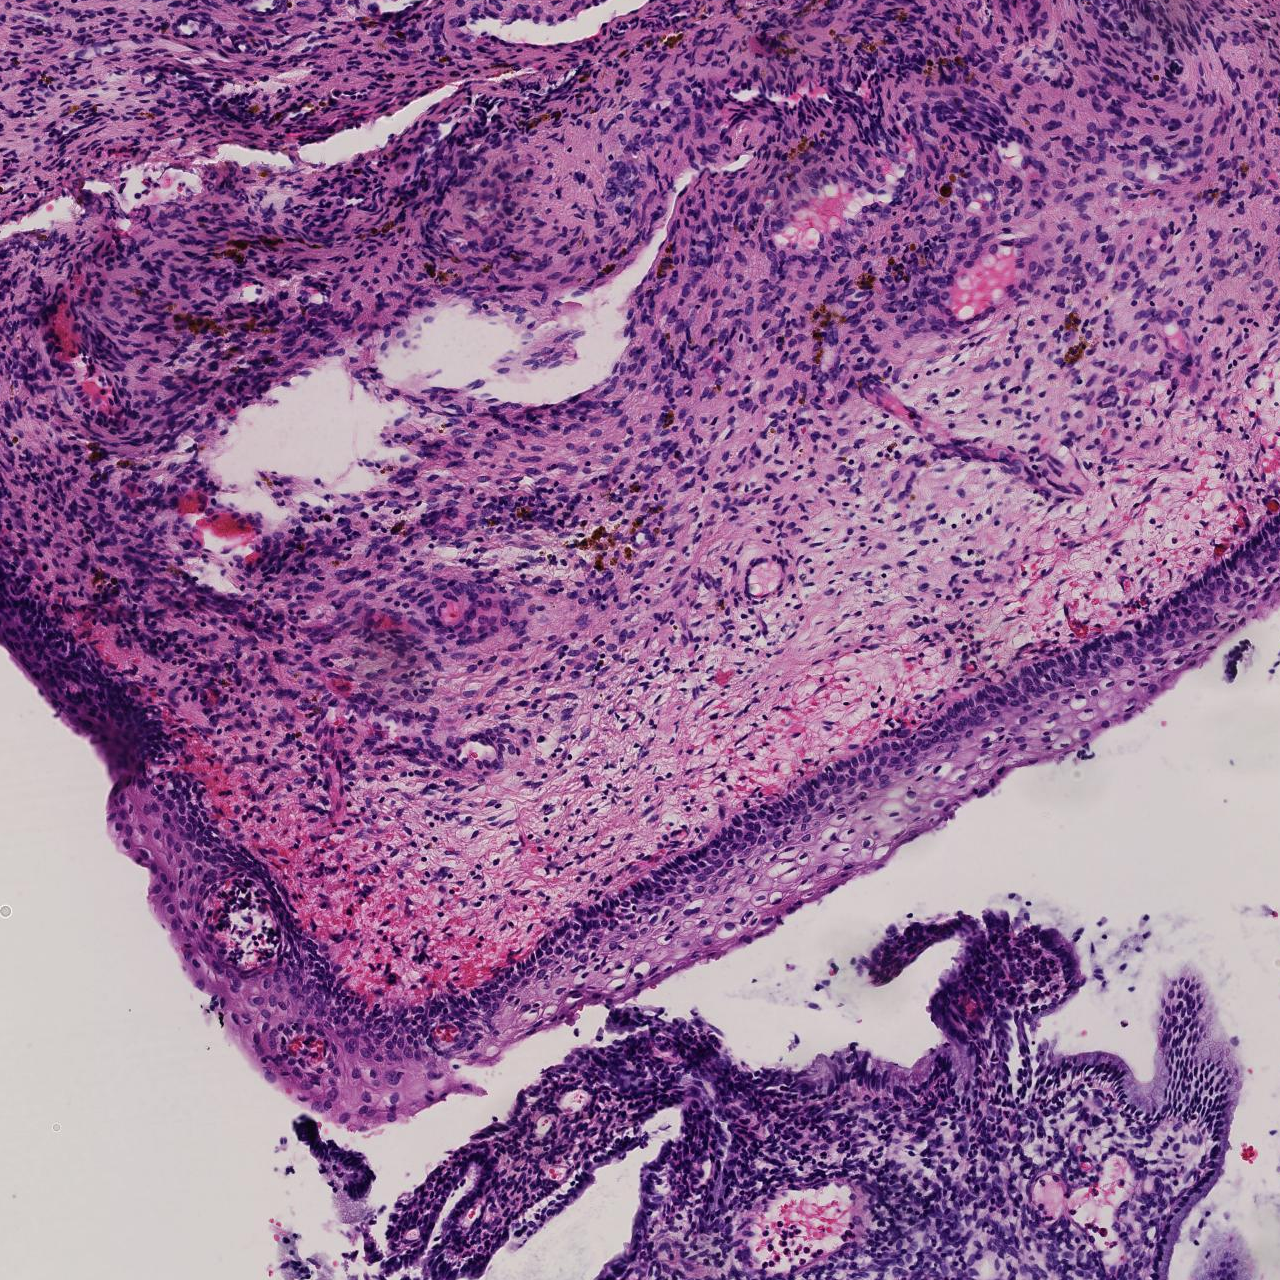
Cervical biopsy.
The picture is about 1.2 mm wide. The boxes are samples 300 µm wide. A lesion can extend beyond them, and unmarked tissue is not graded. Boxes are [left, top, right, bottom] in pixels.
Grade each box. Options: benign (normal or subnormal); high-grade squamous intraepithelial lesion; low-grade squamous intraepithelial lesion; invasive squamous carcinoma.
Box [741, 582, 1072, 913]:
Low-grade squamous intraepithelial lesion.
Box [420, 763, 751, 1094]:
Low-grade squamous intraepithelial lesion.